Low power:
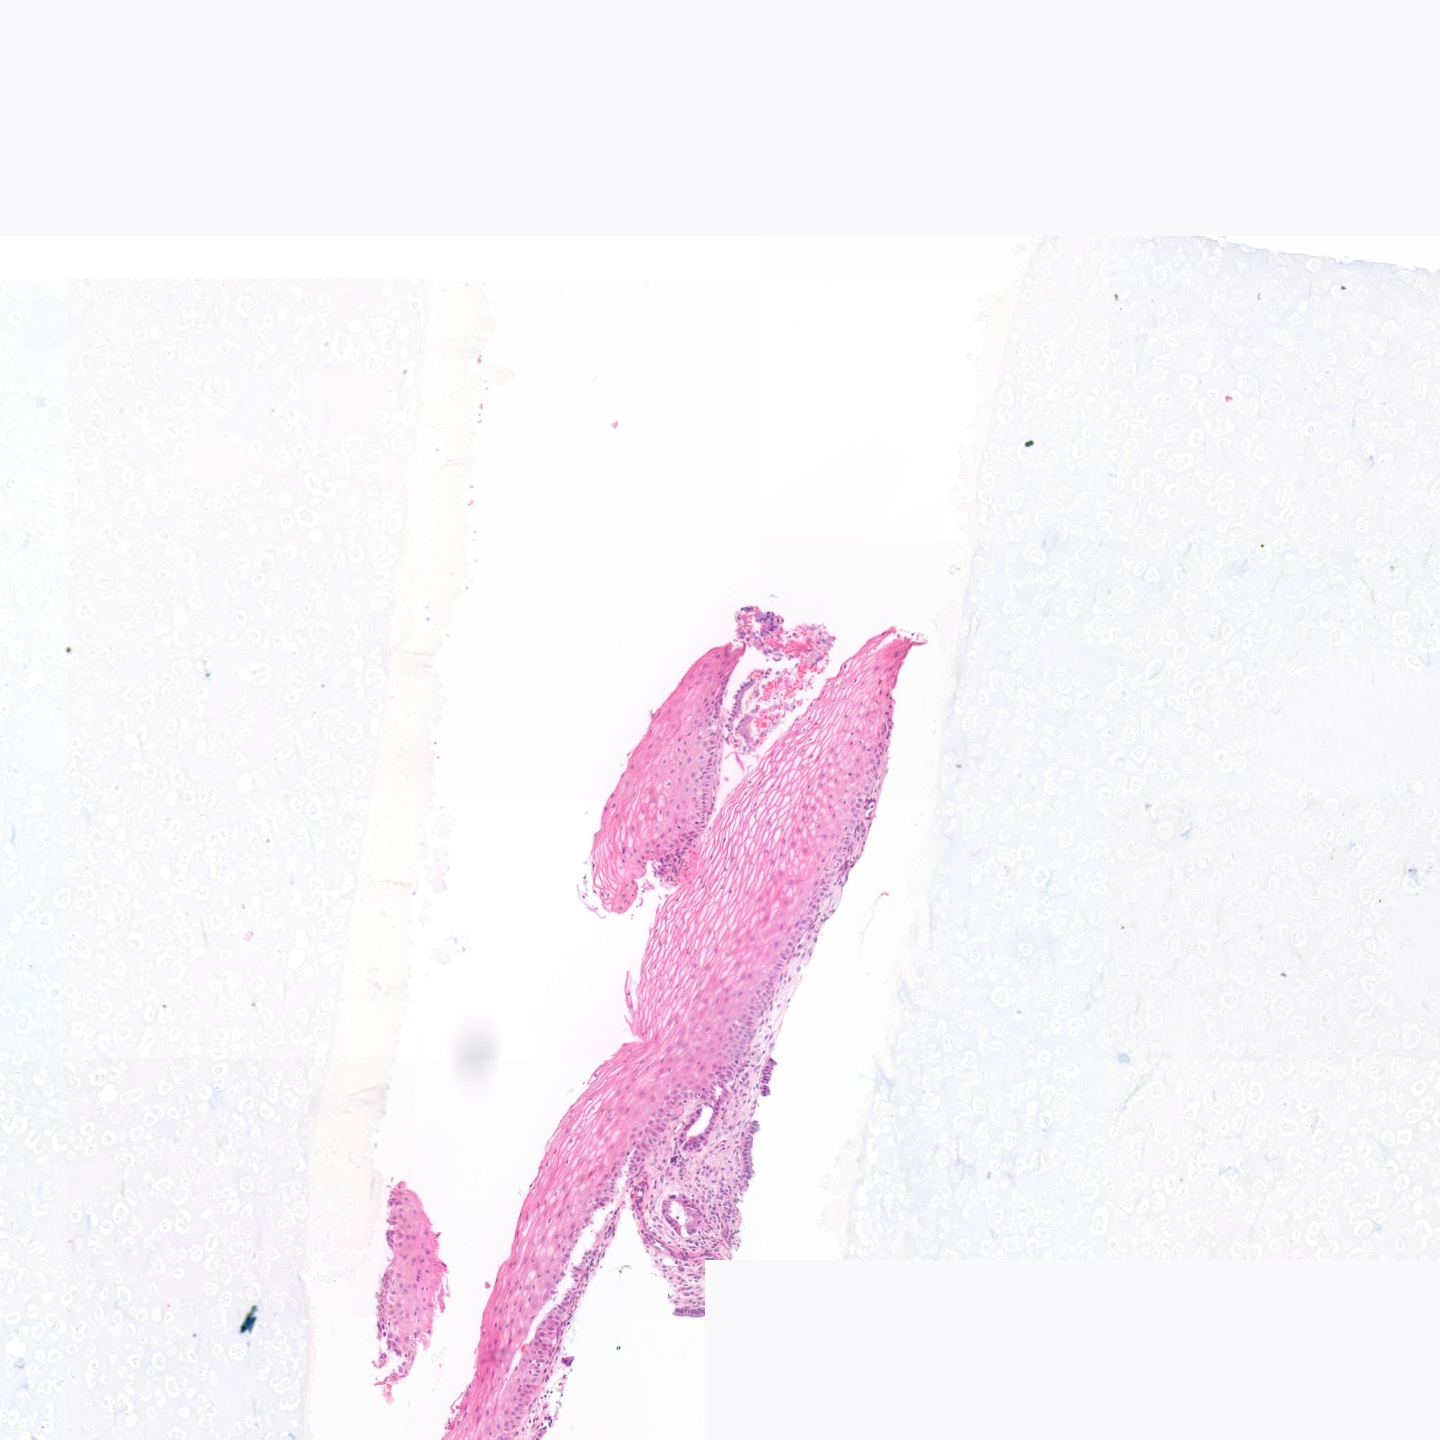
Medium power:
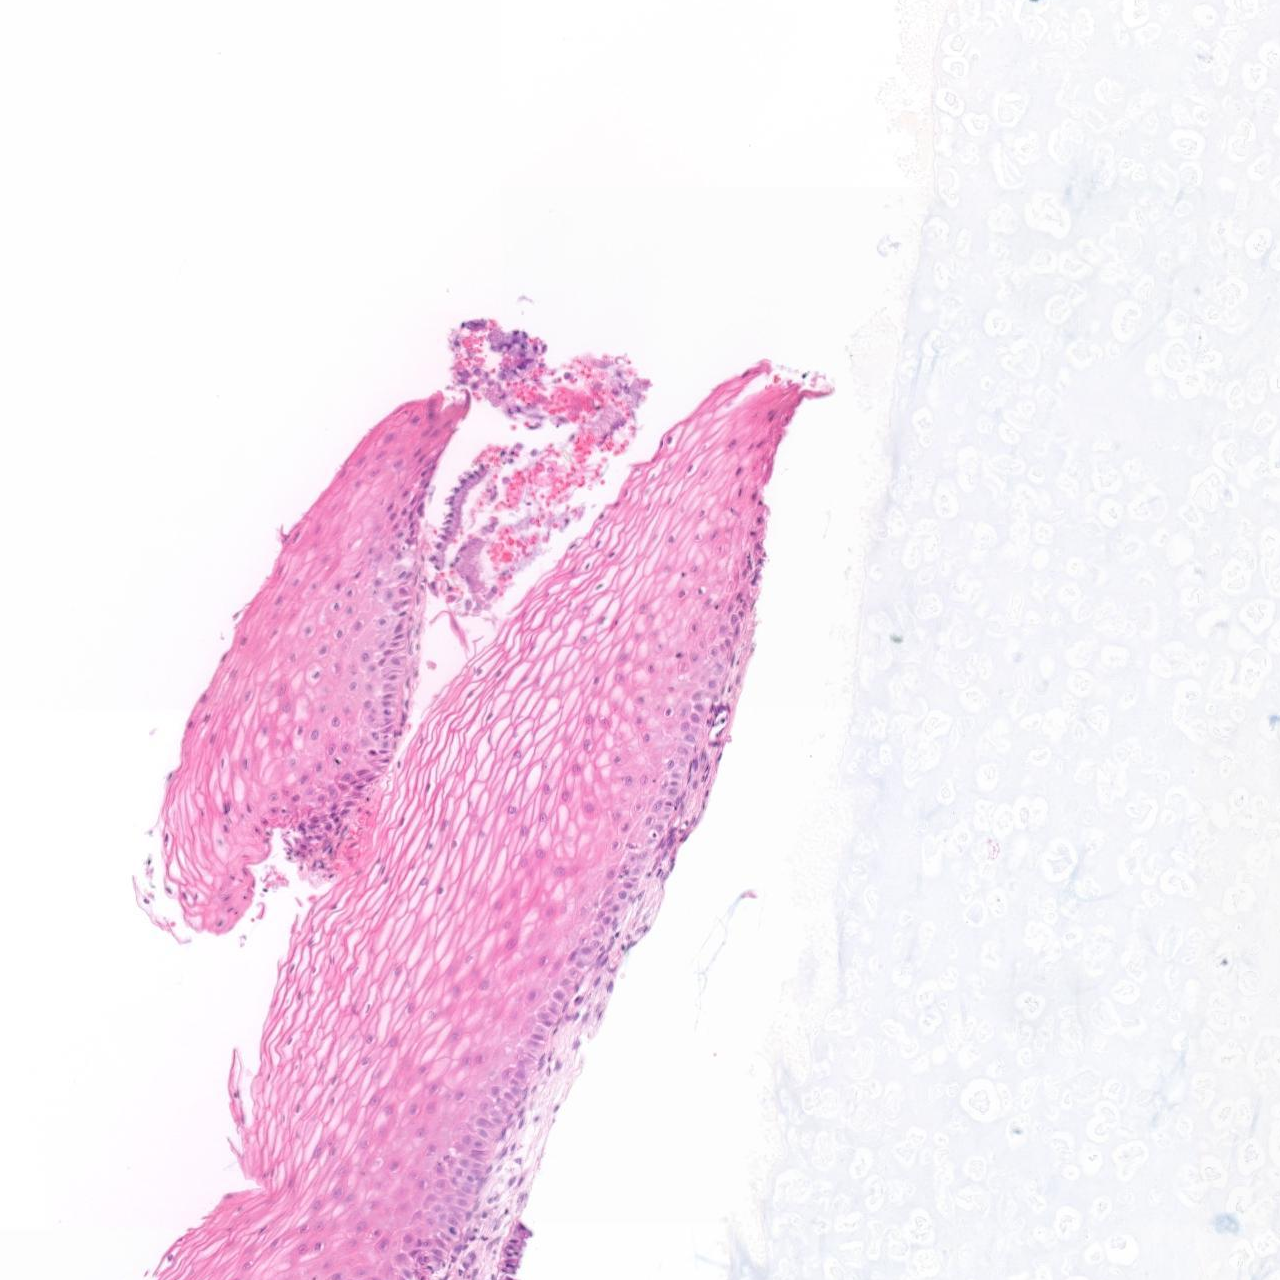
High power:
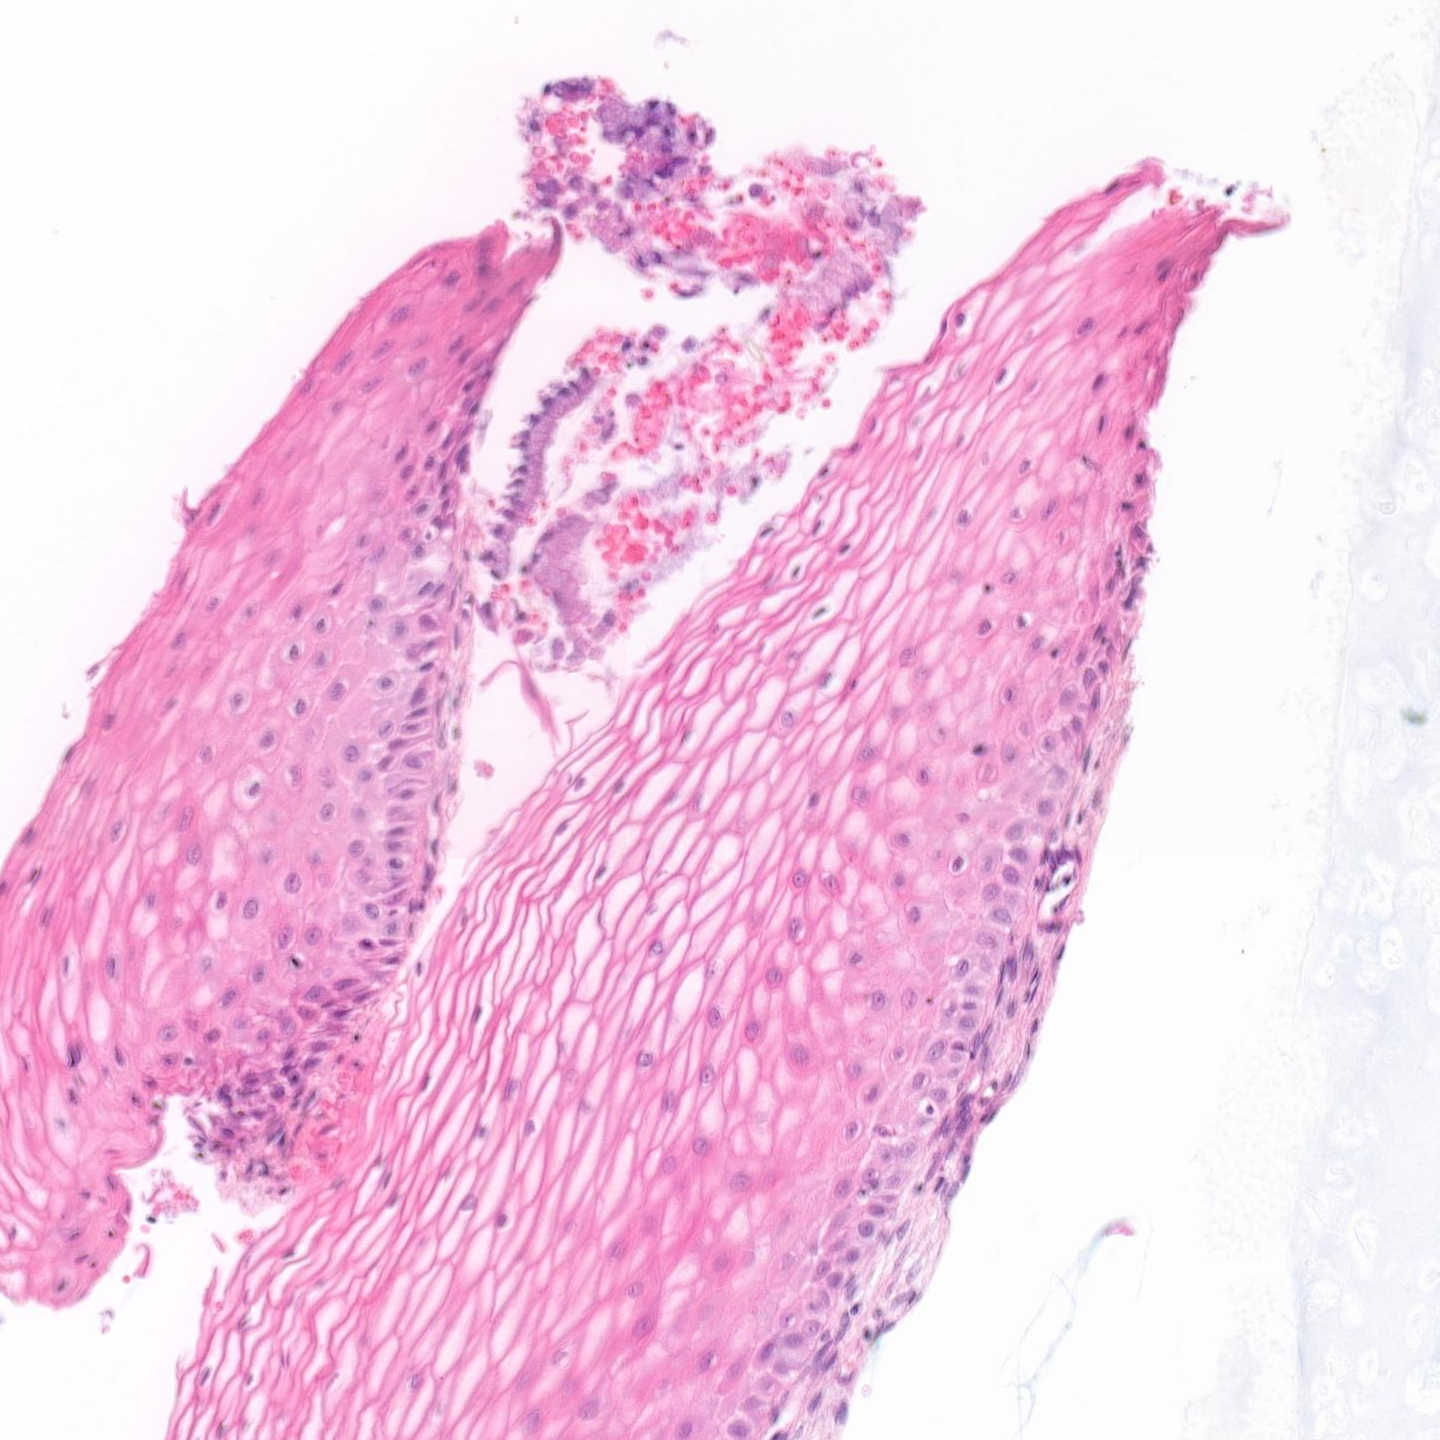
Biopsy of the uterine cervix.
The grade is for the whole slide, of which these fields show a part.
Slide grade: low-grade squamous intraepithelial lesion.